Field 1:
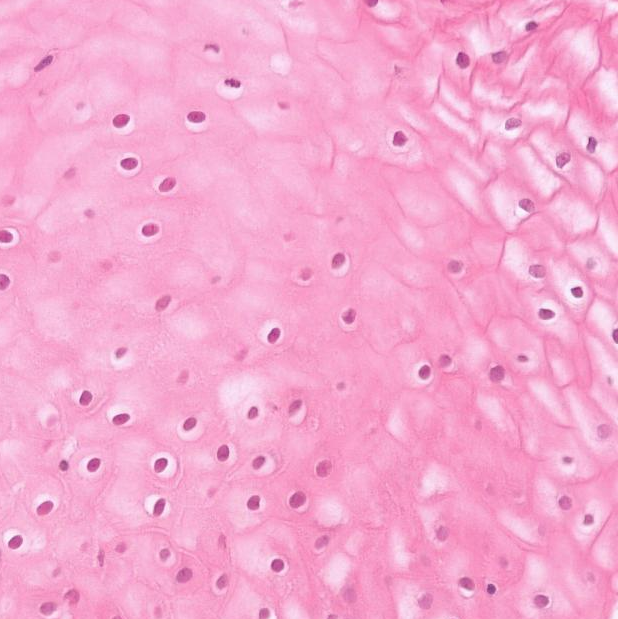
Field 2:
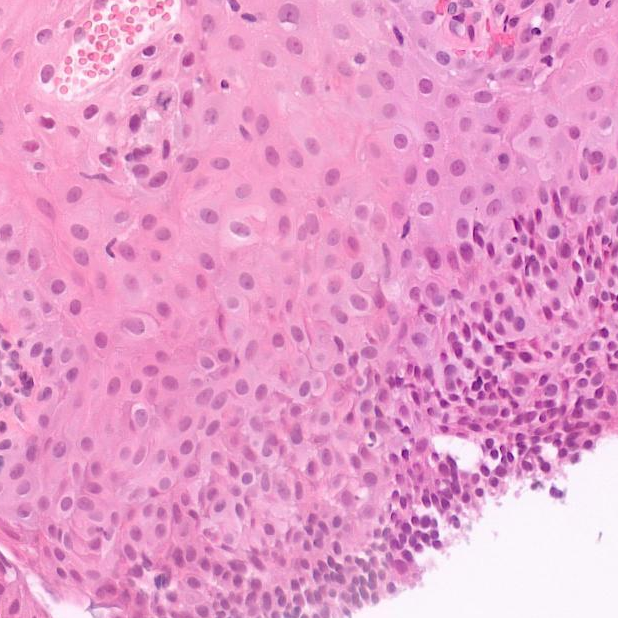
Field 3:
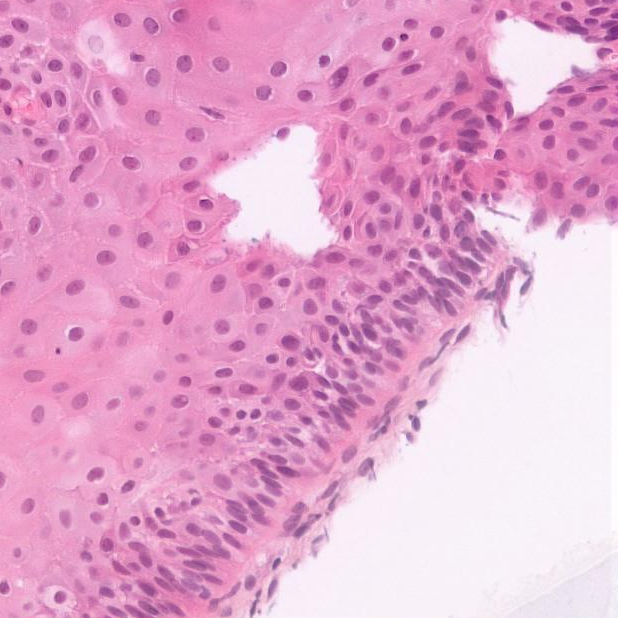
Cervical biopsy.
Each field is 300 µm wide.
Field 1: benign.
Field 2: benign.
Field 3: benign.